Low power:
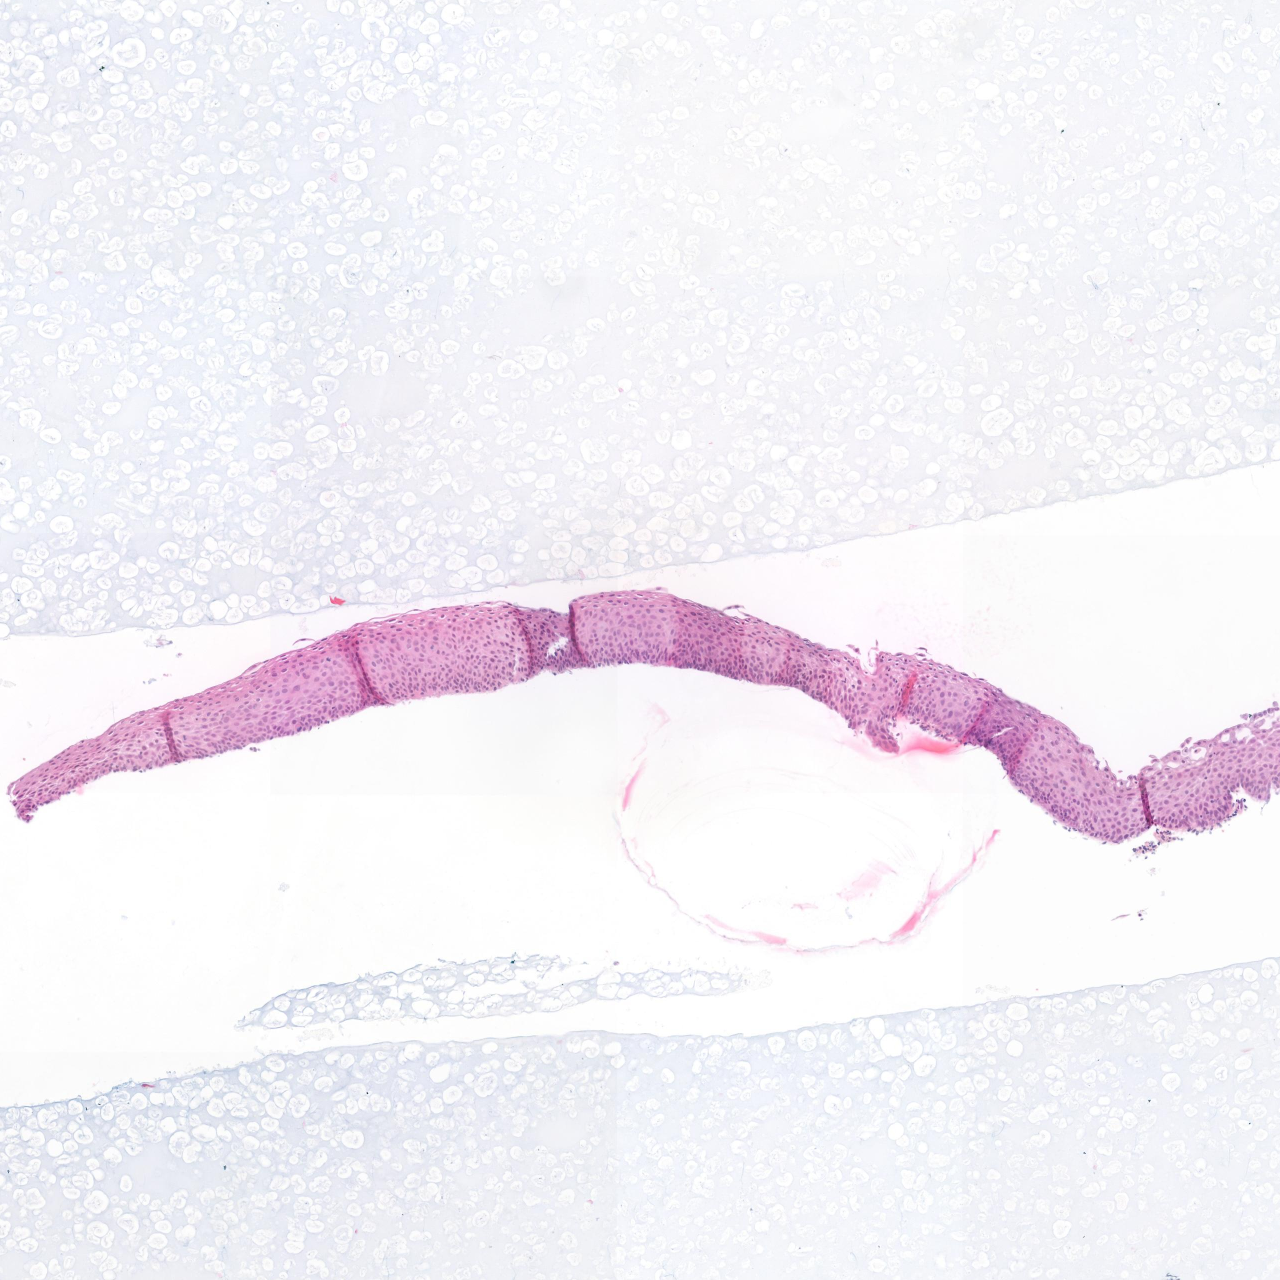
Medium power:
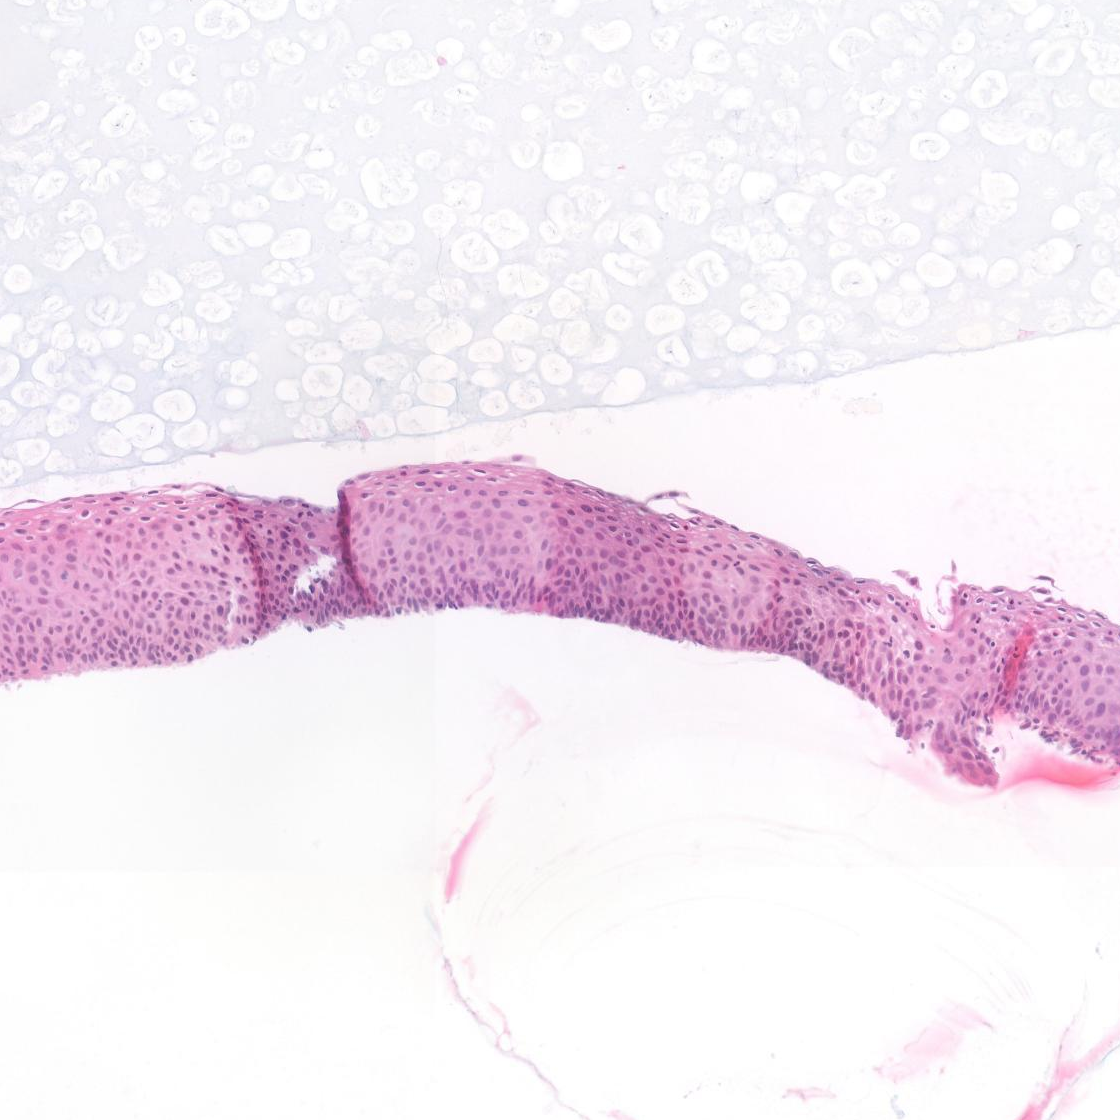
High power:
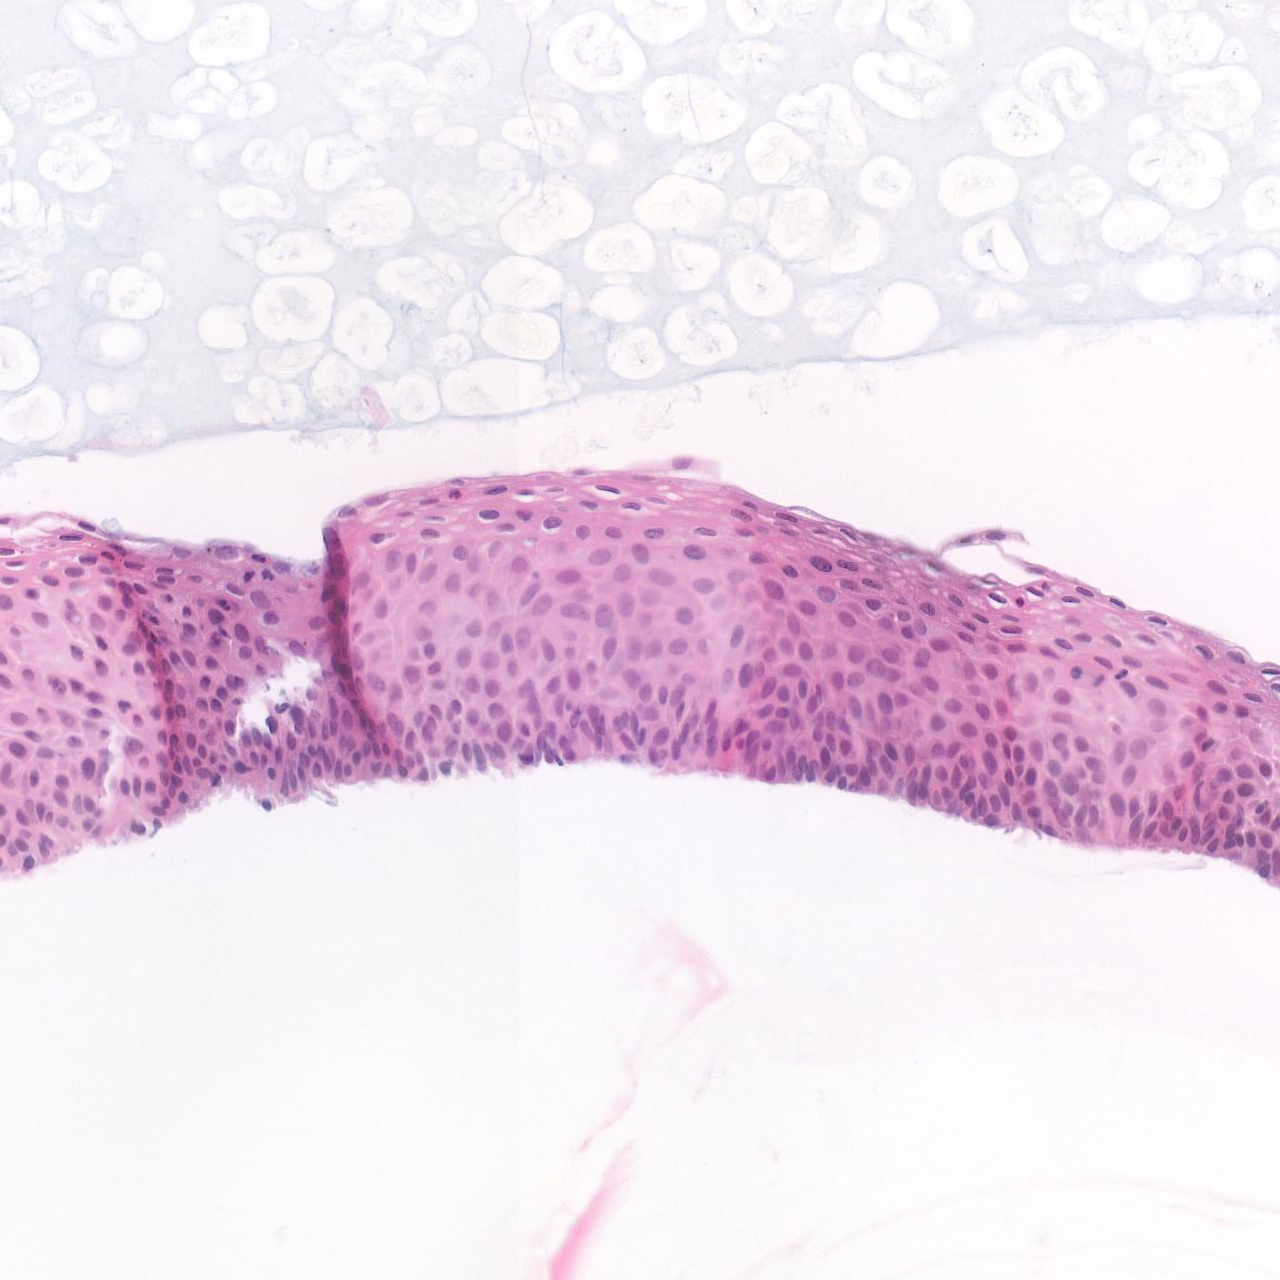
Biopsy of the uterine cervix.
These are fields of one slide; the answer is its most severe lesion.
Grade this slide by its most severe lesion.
Slide grade: high-grade squamous intraepithelial lesion.